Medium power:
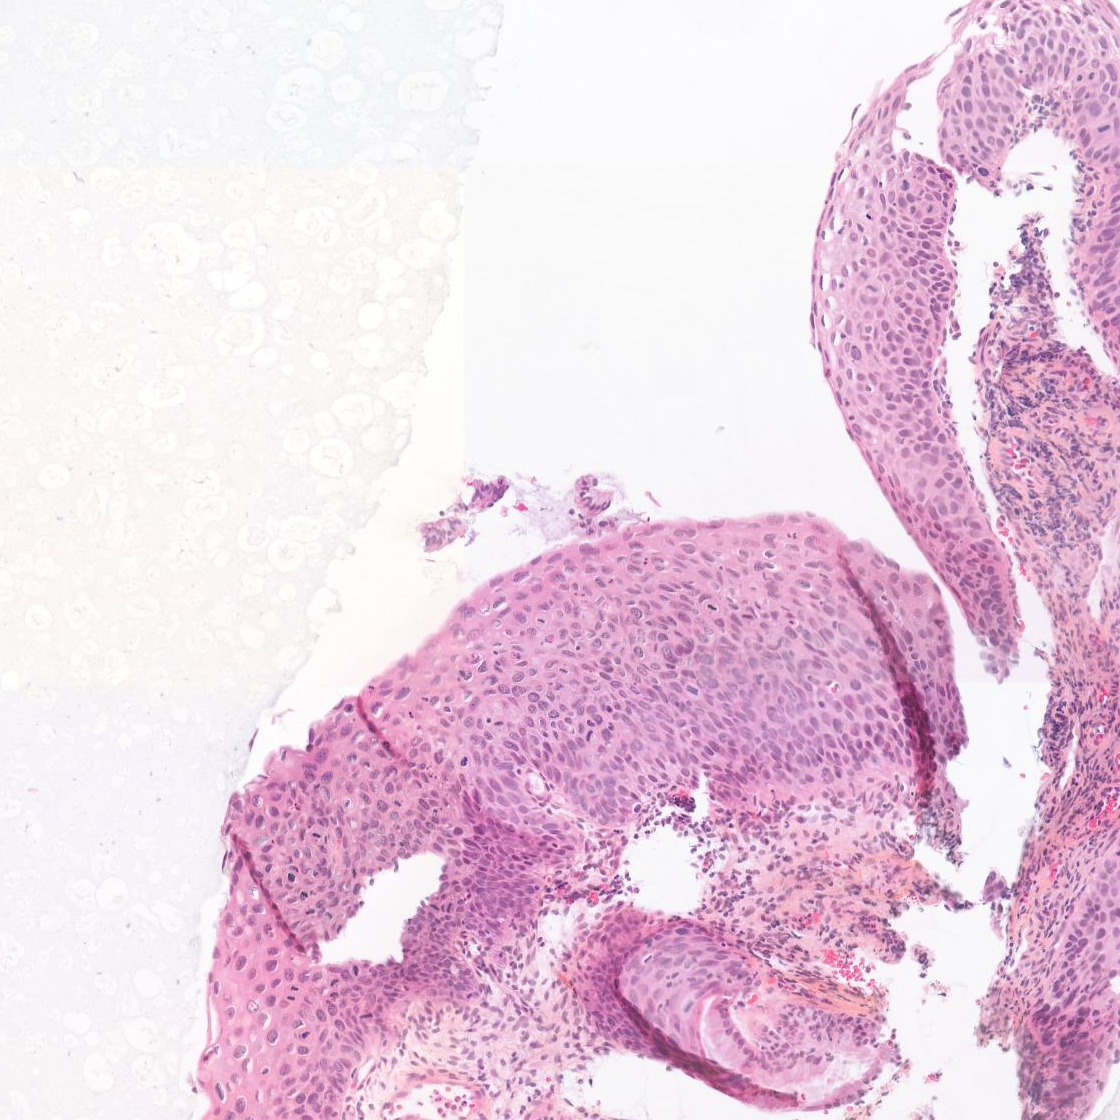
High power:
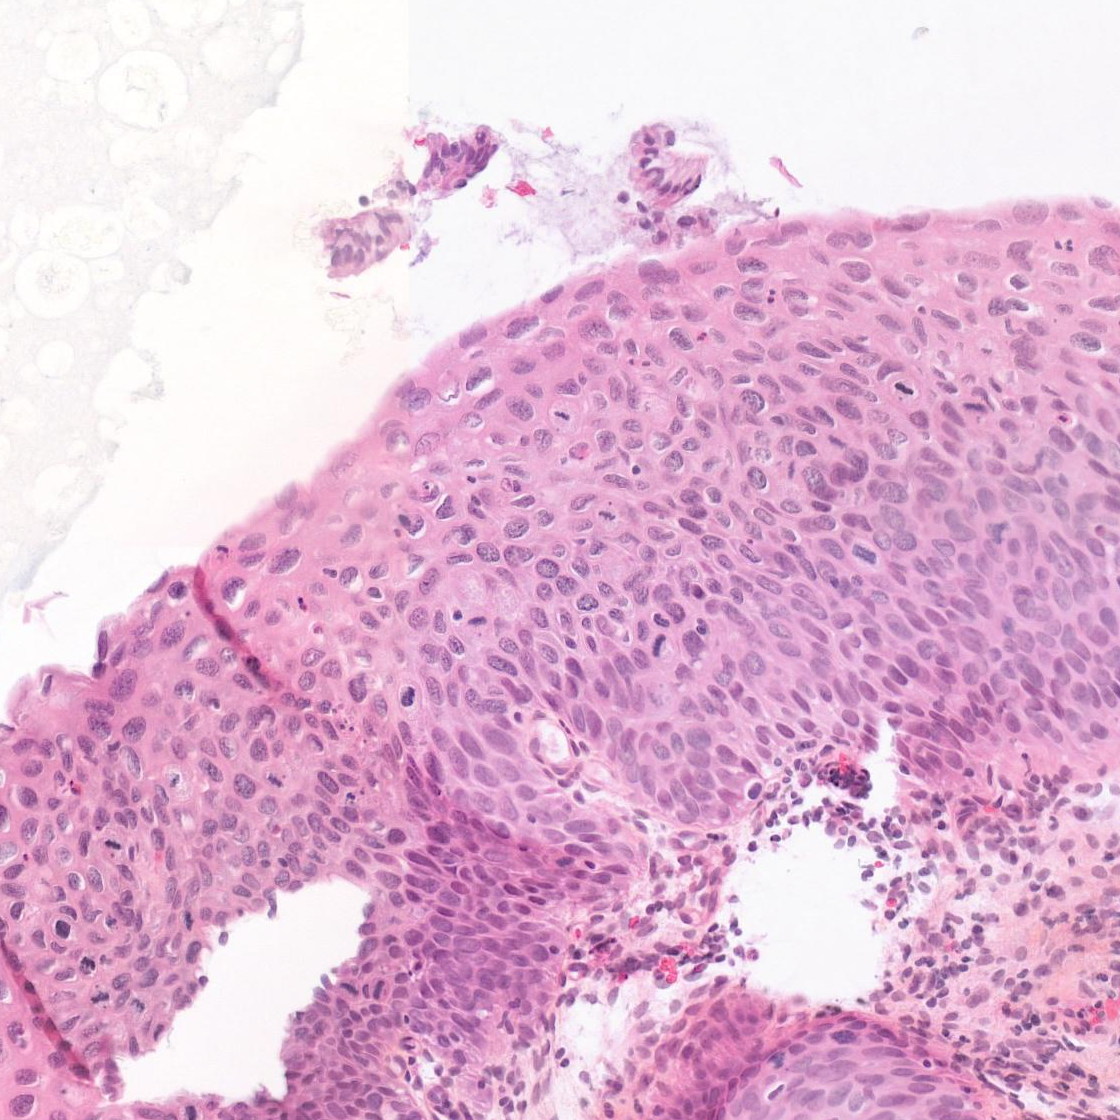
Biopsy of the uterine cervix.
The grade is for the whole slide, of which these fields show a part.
High-grade squamous intraepithelial lesion.